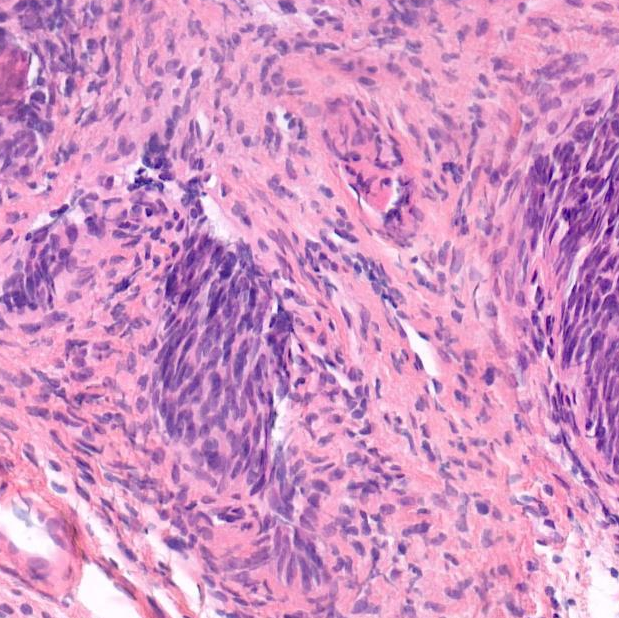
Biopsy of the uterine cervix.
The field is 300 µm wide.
Invasive cancer (squamous carcinoma).